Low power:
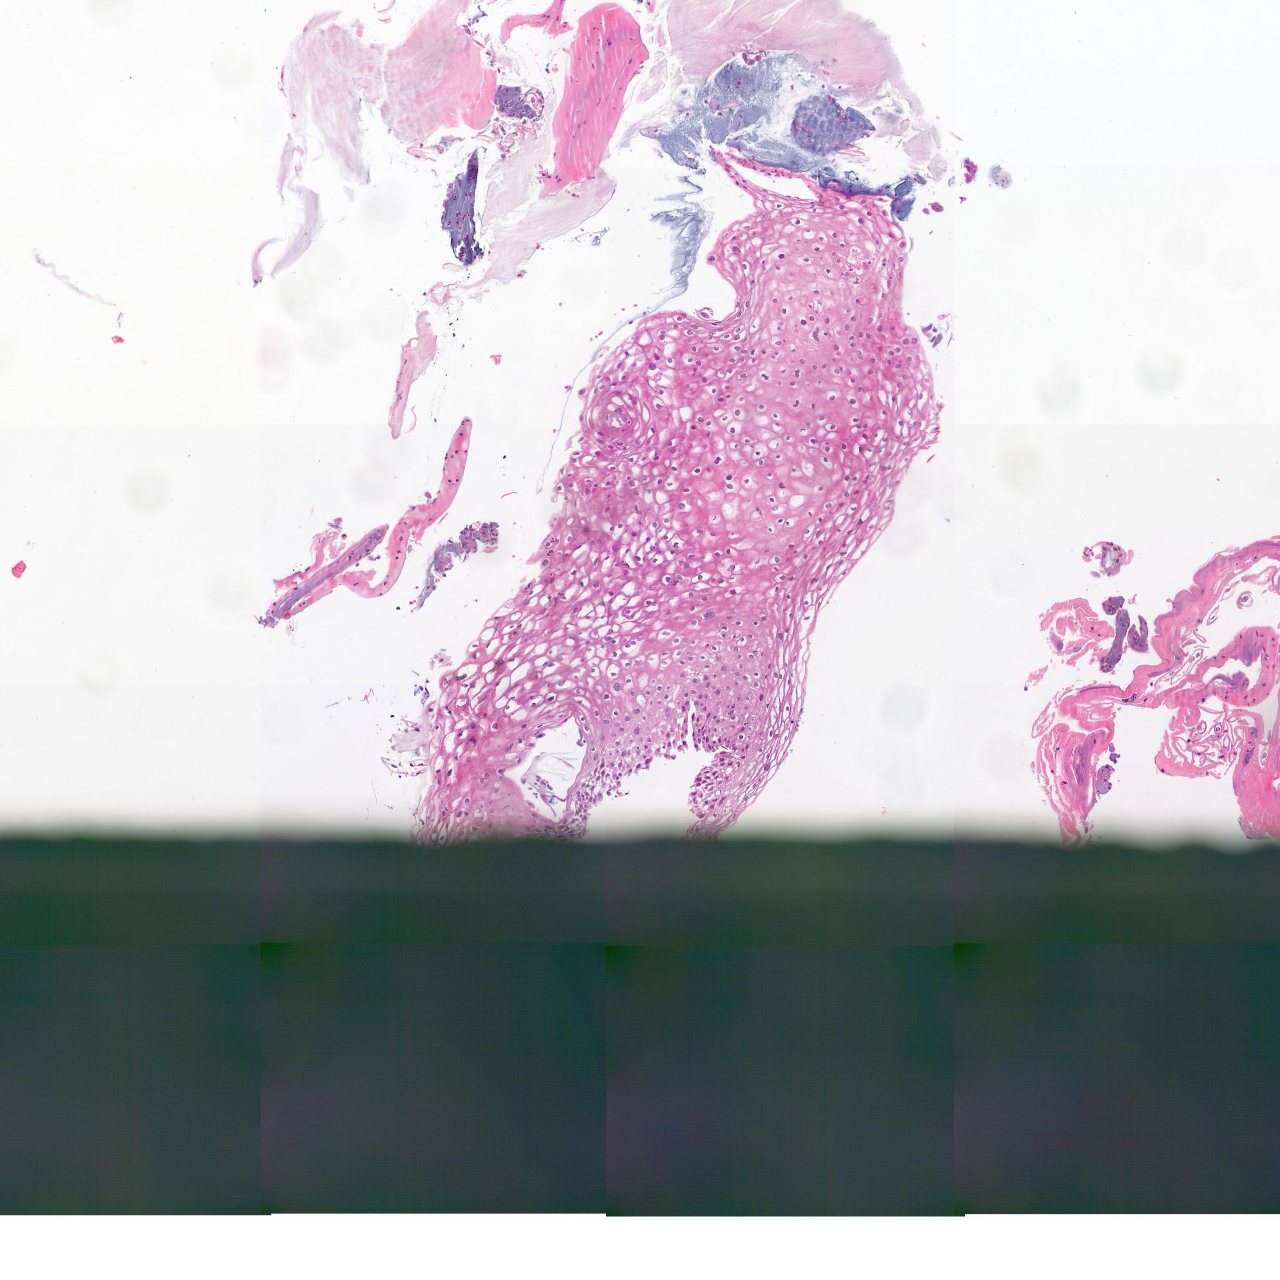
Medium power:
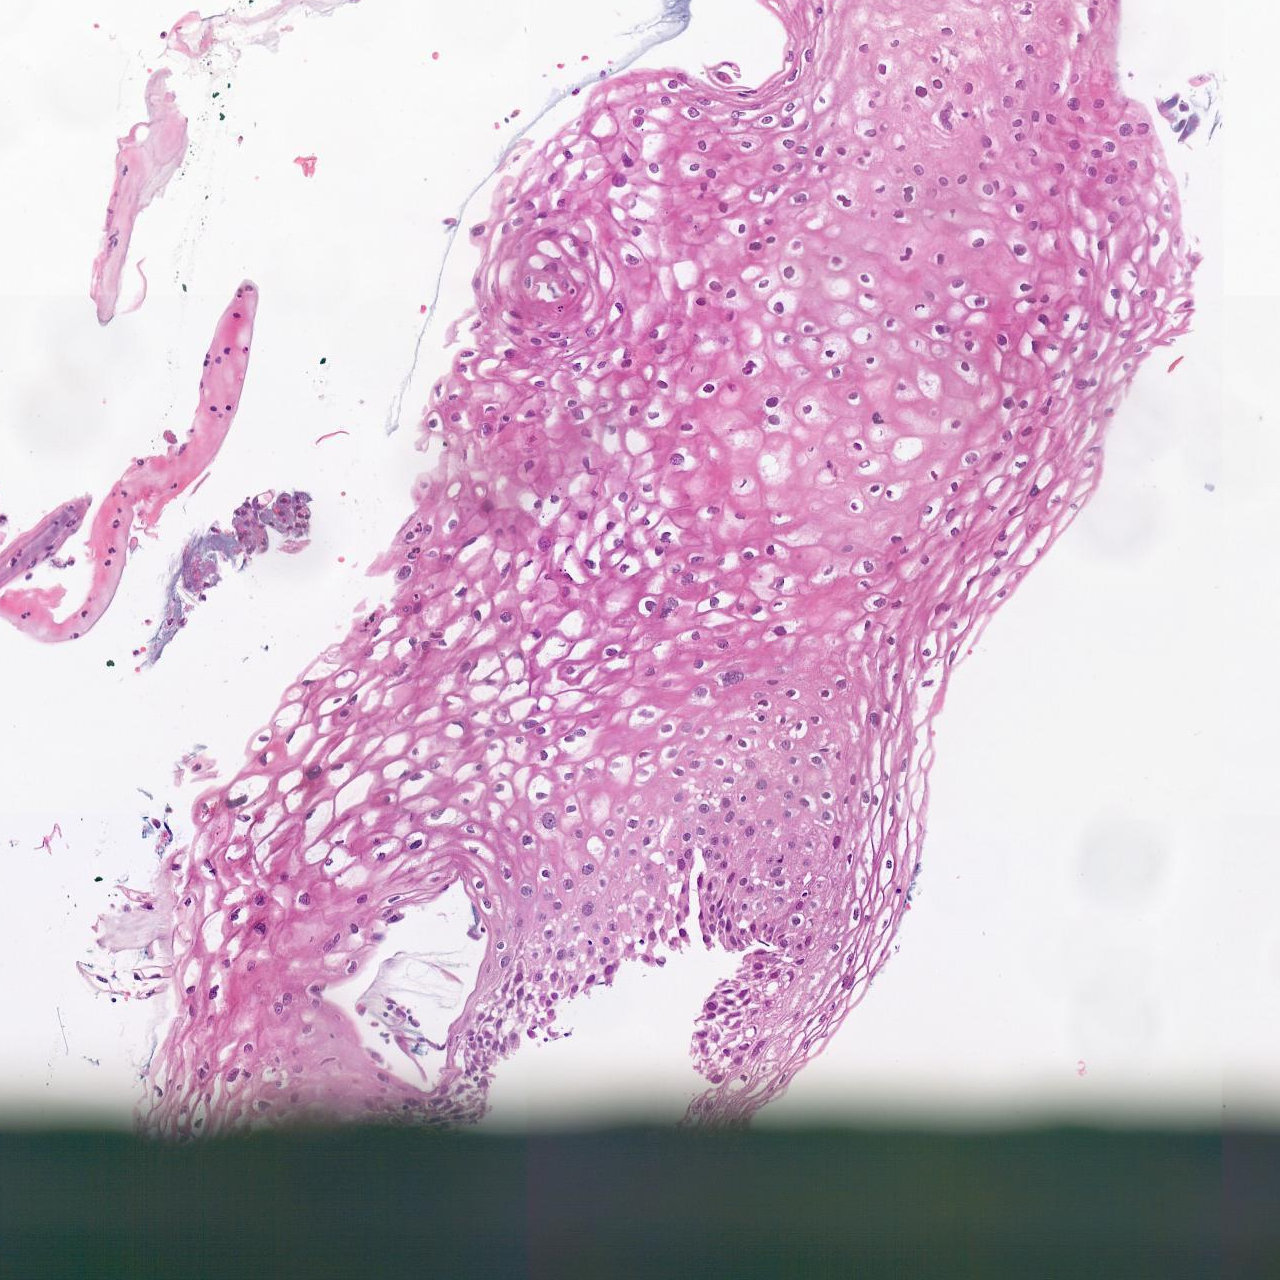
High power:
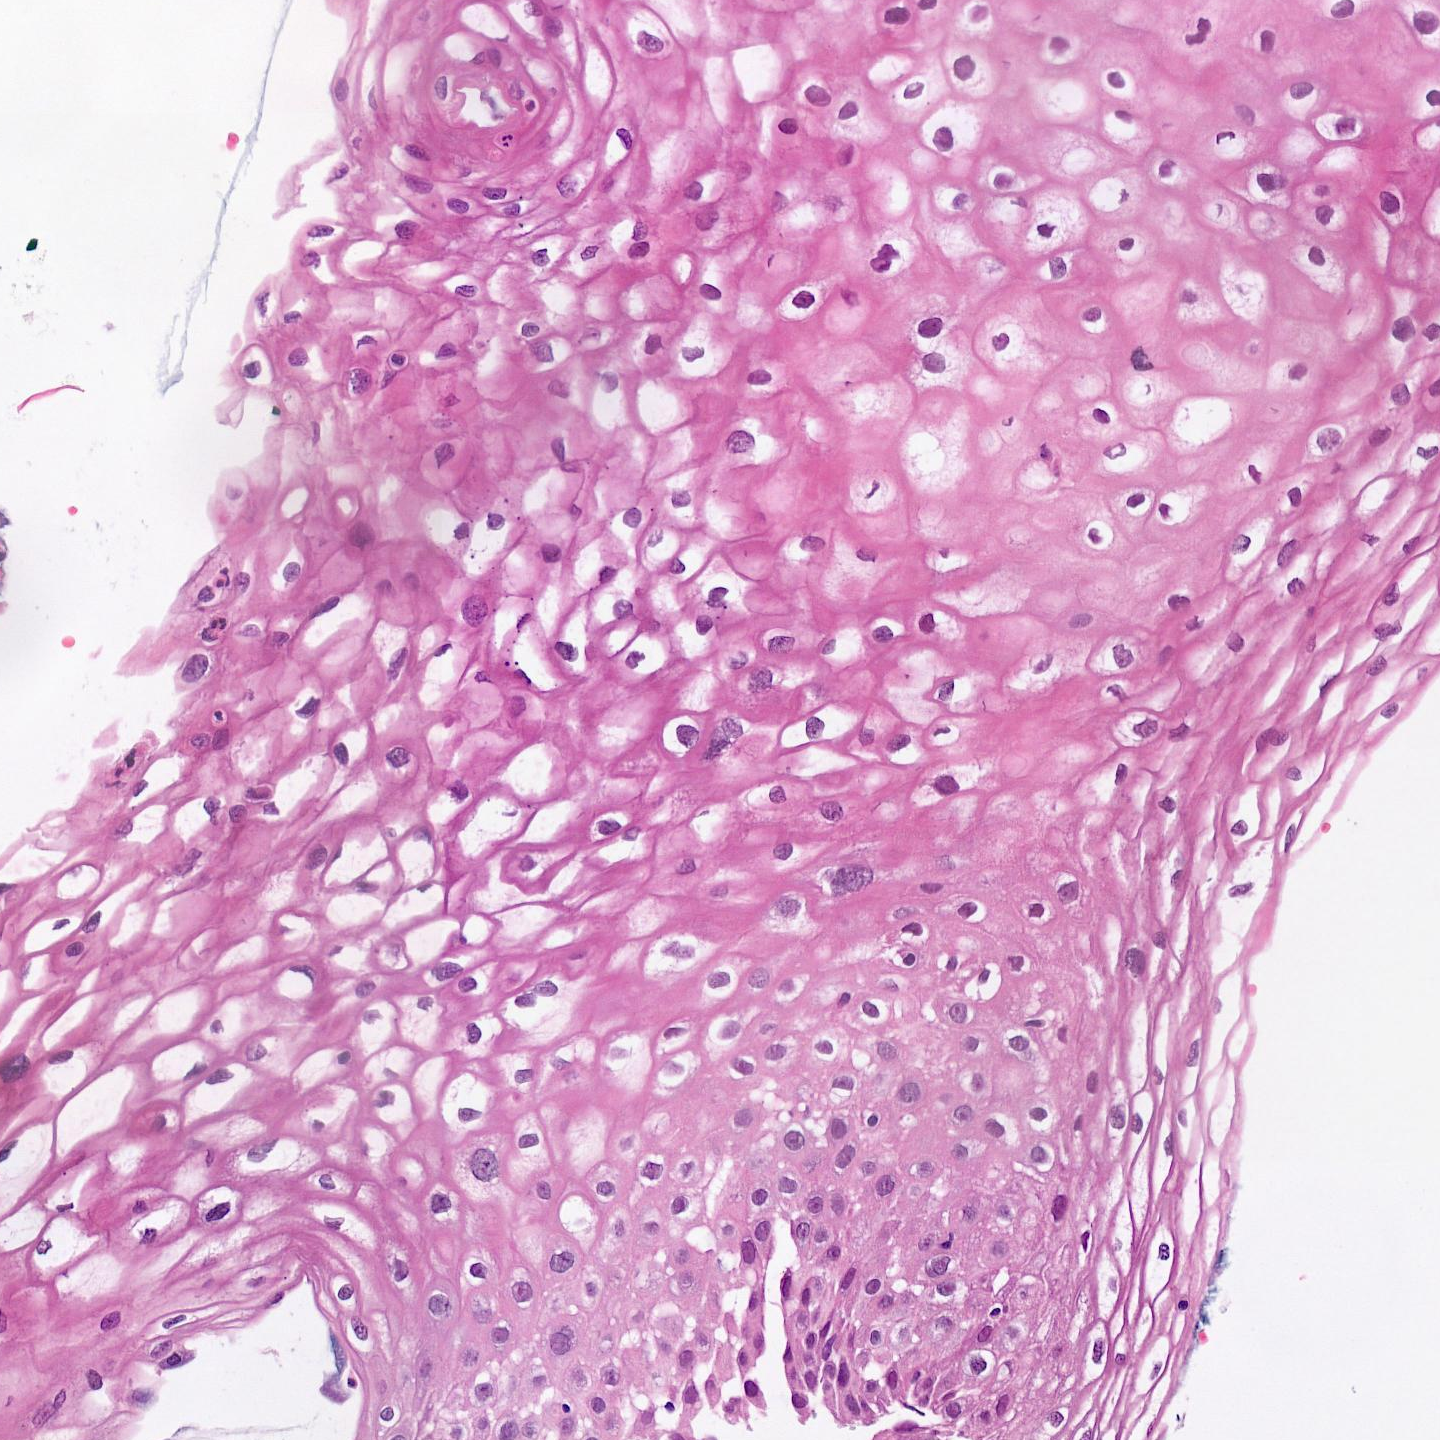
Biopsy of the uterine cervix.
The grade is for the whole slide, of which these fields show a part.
Low-grade squamous intraepithelial lesion.